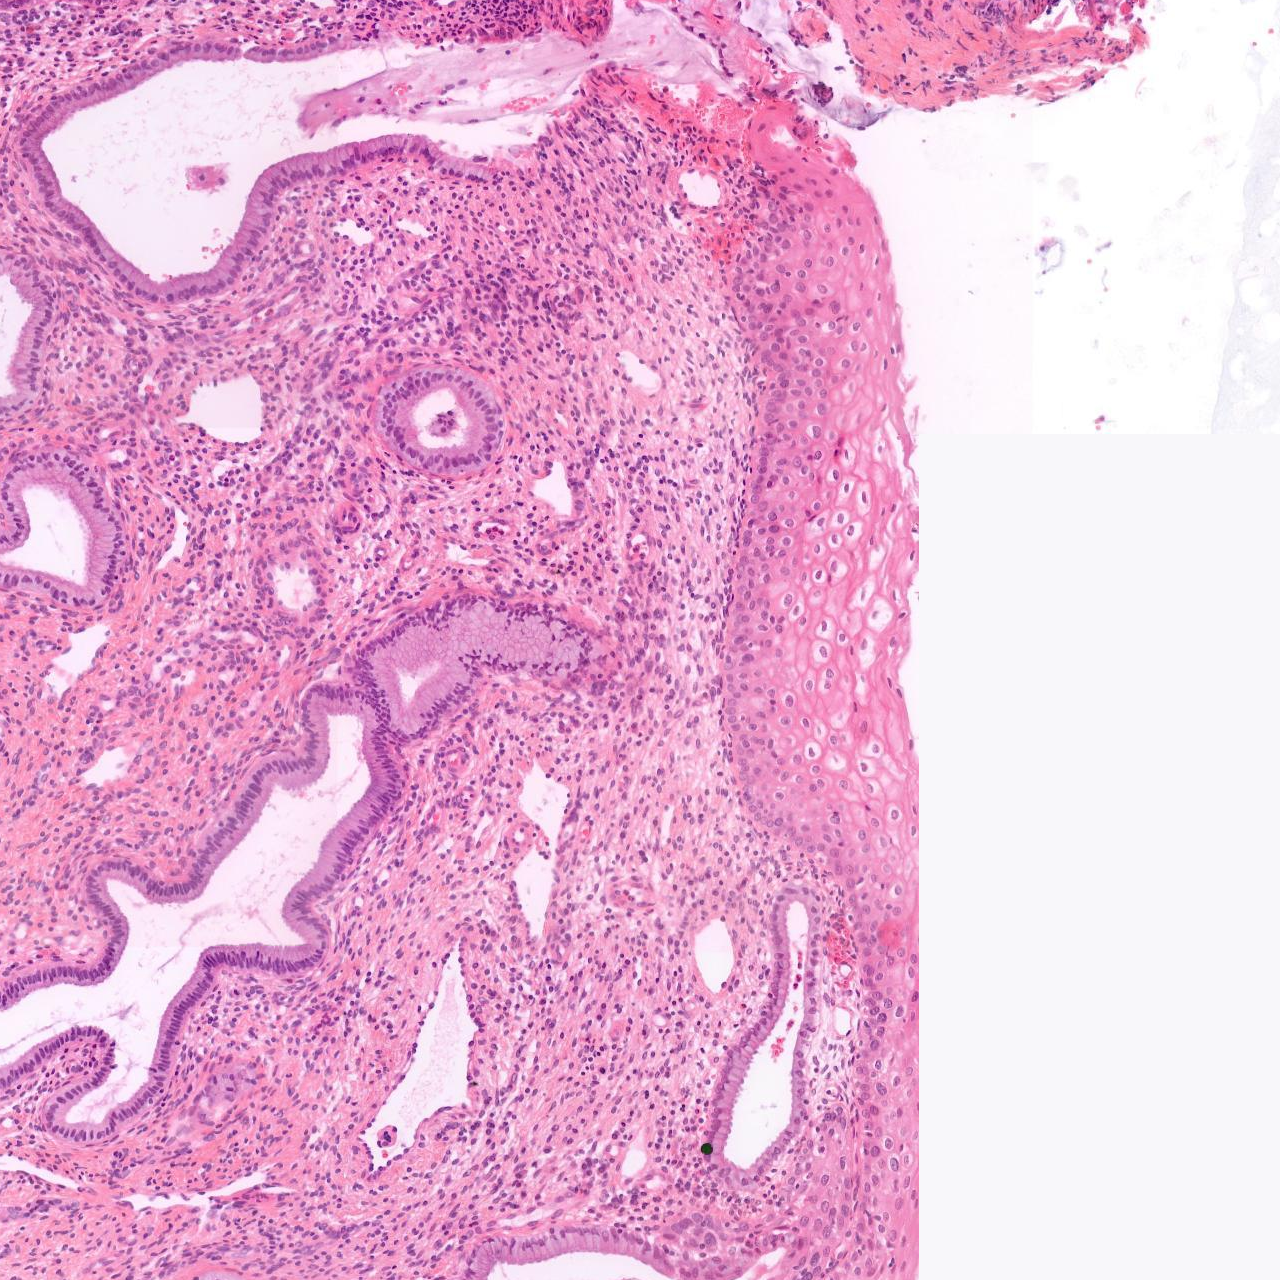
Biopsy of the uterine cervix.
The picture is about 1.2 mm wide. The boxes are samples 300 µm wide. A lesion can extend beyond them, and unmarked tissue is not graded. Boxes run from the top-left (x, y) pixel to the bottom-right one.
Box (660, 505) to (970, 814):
LSIL (low-grade squamous intraepithelial lesion).